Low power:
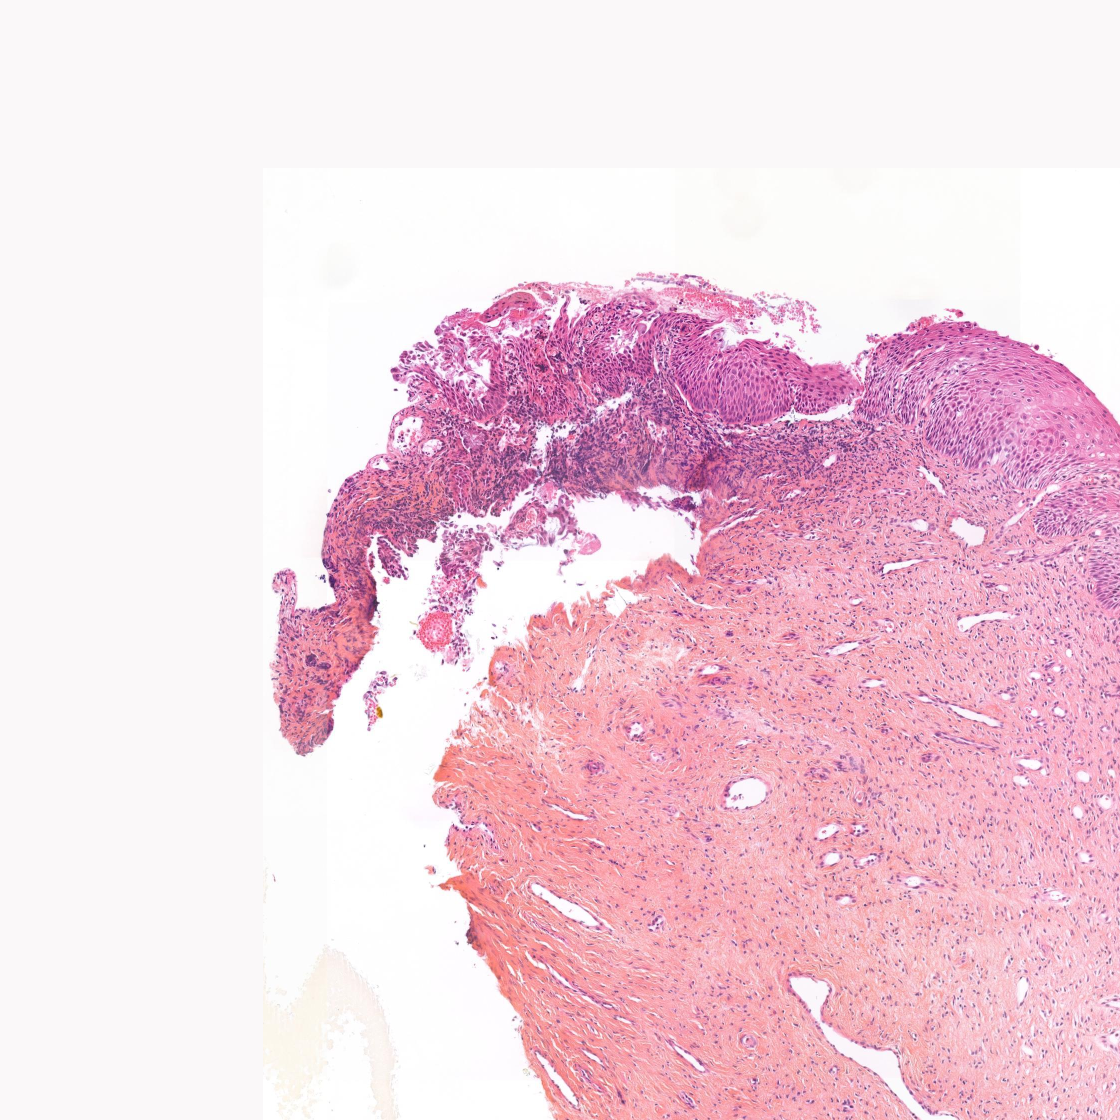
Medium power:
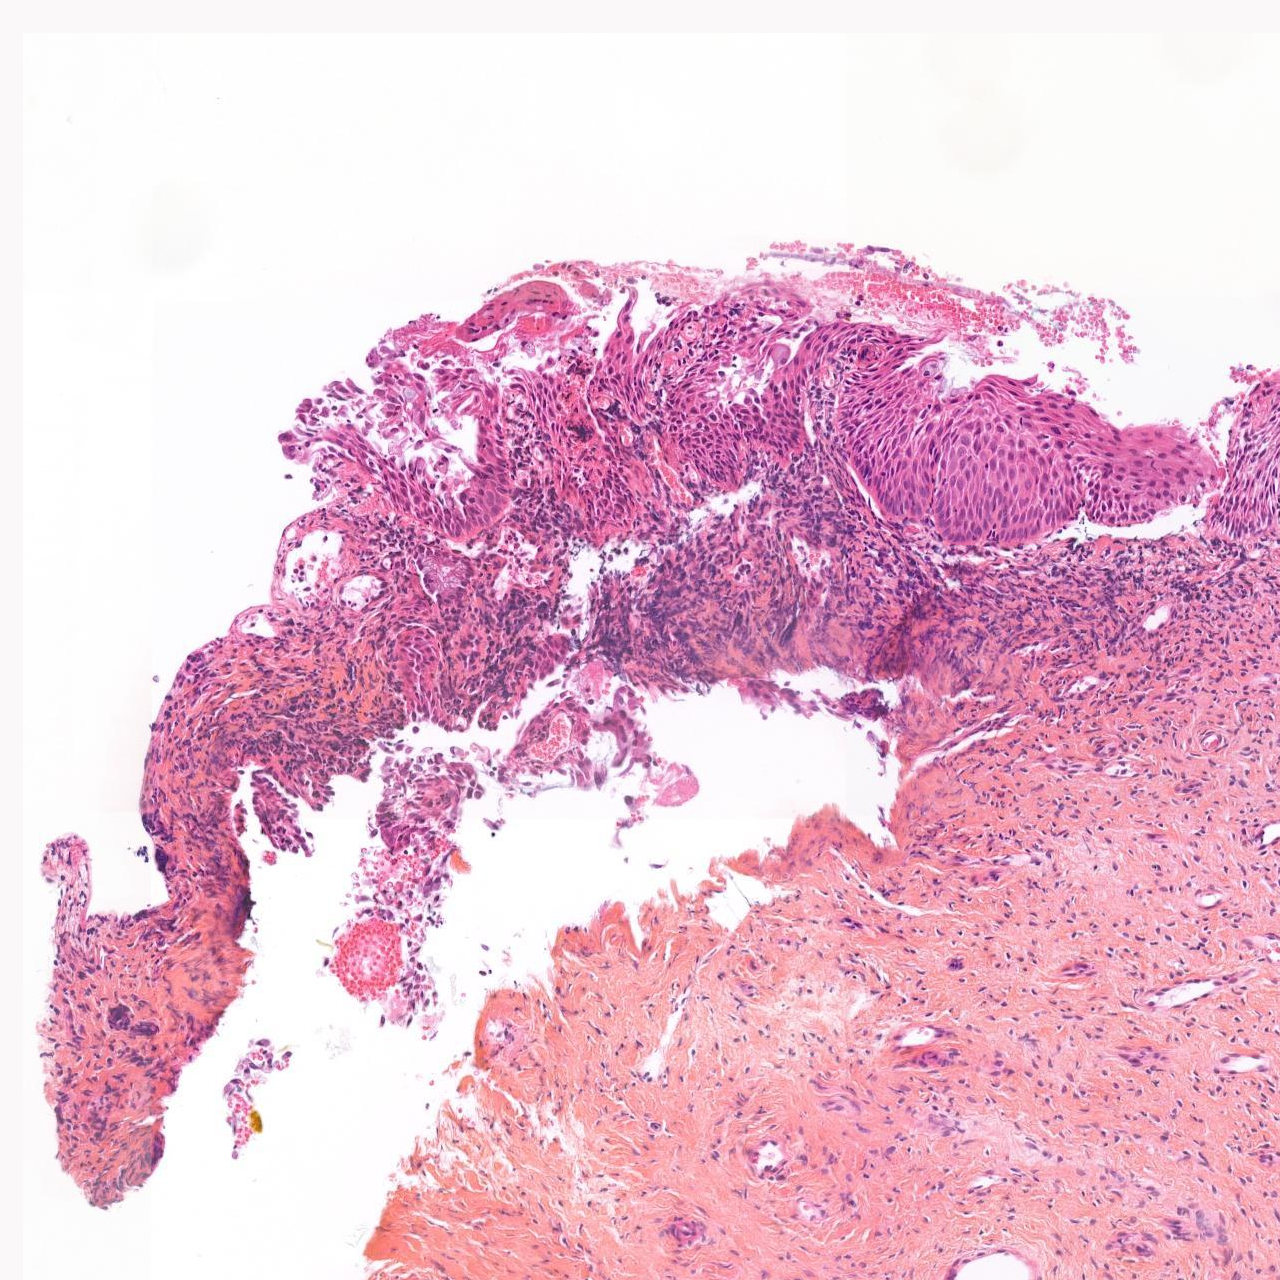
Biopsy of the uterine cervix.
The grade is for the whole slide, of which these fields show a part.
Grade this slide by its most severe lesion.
HSIL (high-grade squamous intraepithelial lesion).